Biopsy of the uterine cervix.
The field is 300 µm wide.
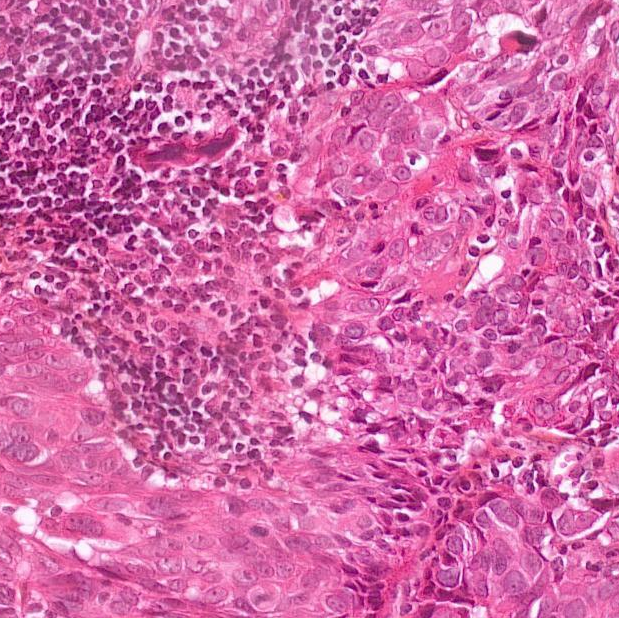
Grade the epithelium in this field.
Invasive squamous carcinoma.